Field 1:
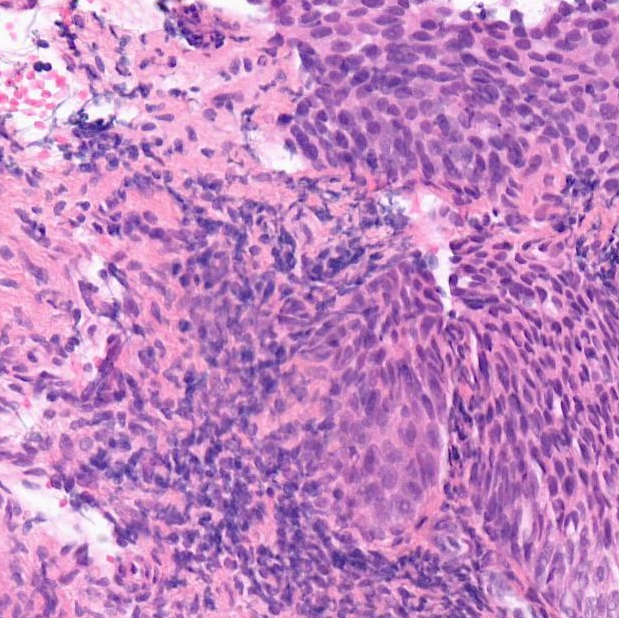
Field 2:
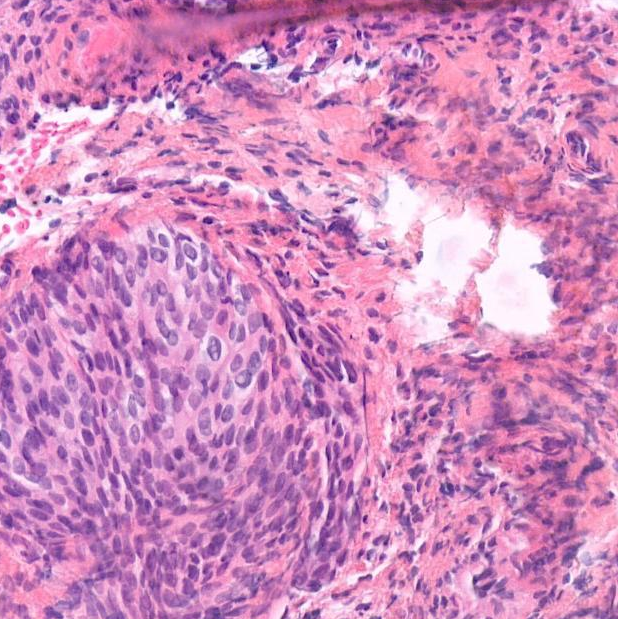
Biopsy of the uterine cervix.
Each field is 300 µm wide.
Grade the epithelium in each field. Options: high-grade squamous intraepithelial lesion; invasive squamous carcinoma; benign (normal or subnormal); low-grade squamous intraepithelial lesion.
Field 1: invasive squamous carcinoma.
Field 2: invasive squamous carcinoma.